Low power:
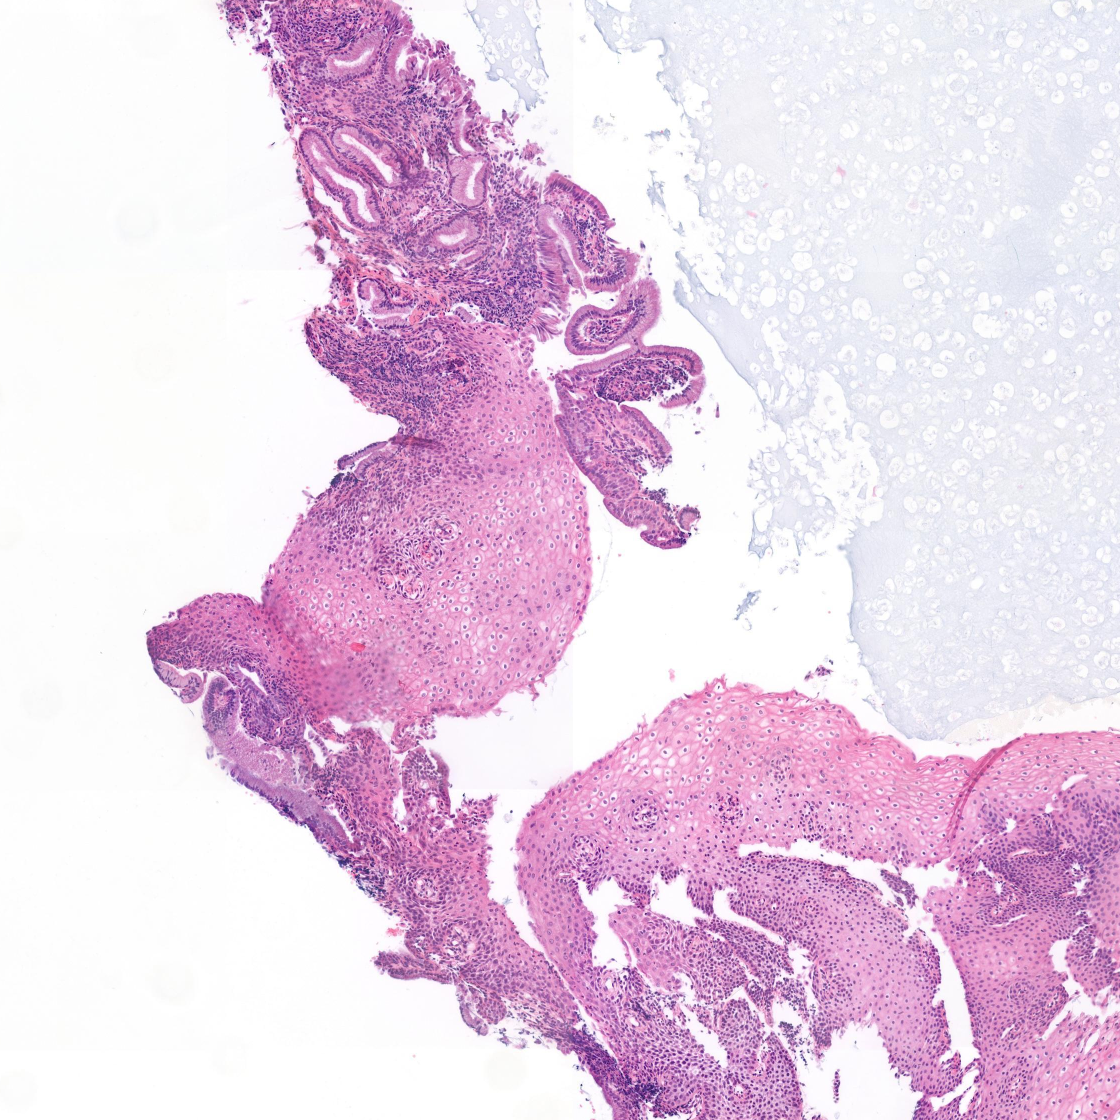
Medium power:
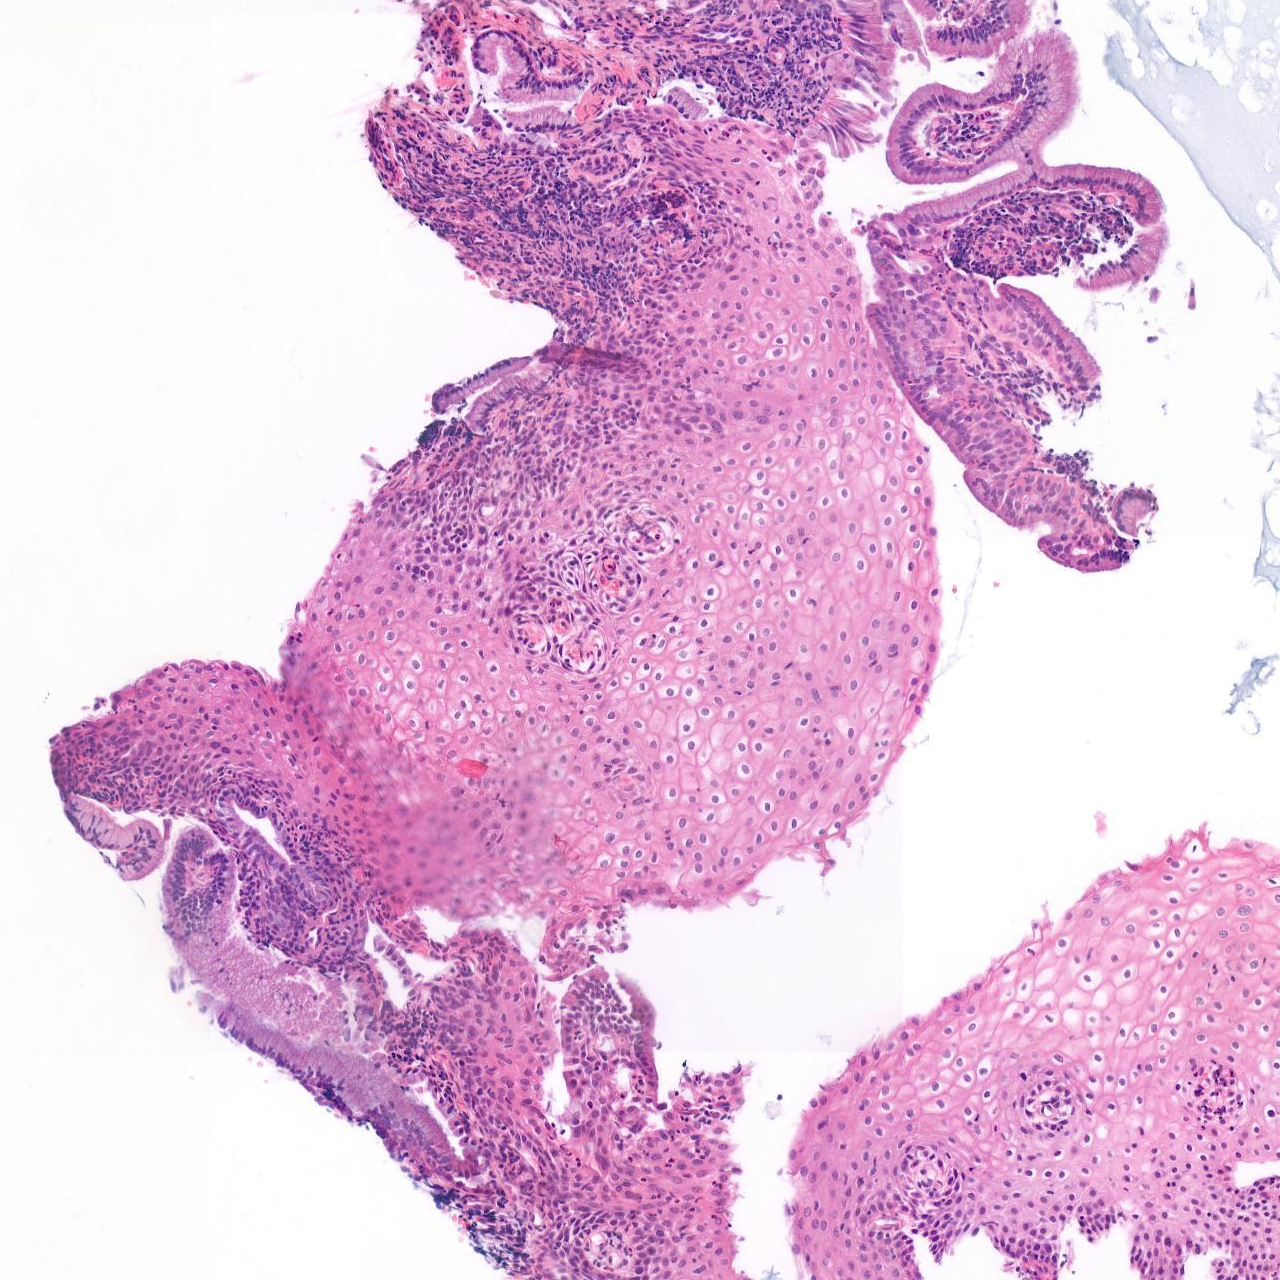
Biopsy of the uterine cervix.
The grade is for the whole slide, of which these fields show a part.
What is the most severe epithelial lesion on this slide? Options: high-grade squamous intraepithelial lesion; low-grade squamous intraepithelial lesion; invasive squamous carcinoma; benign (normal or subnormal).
Low-grade squamous intraepithelial lesion.